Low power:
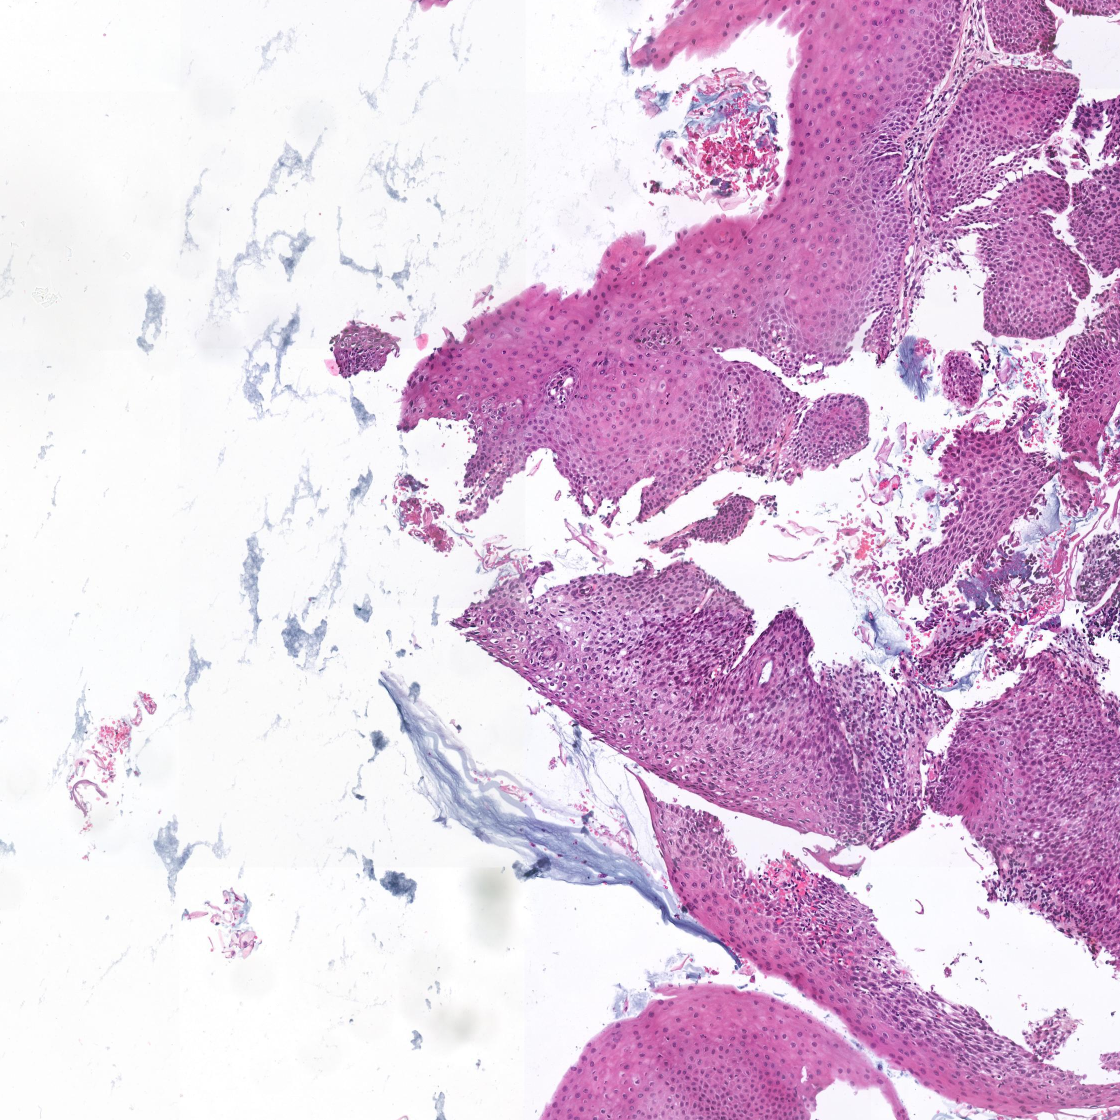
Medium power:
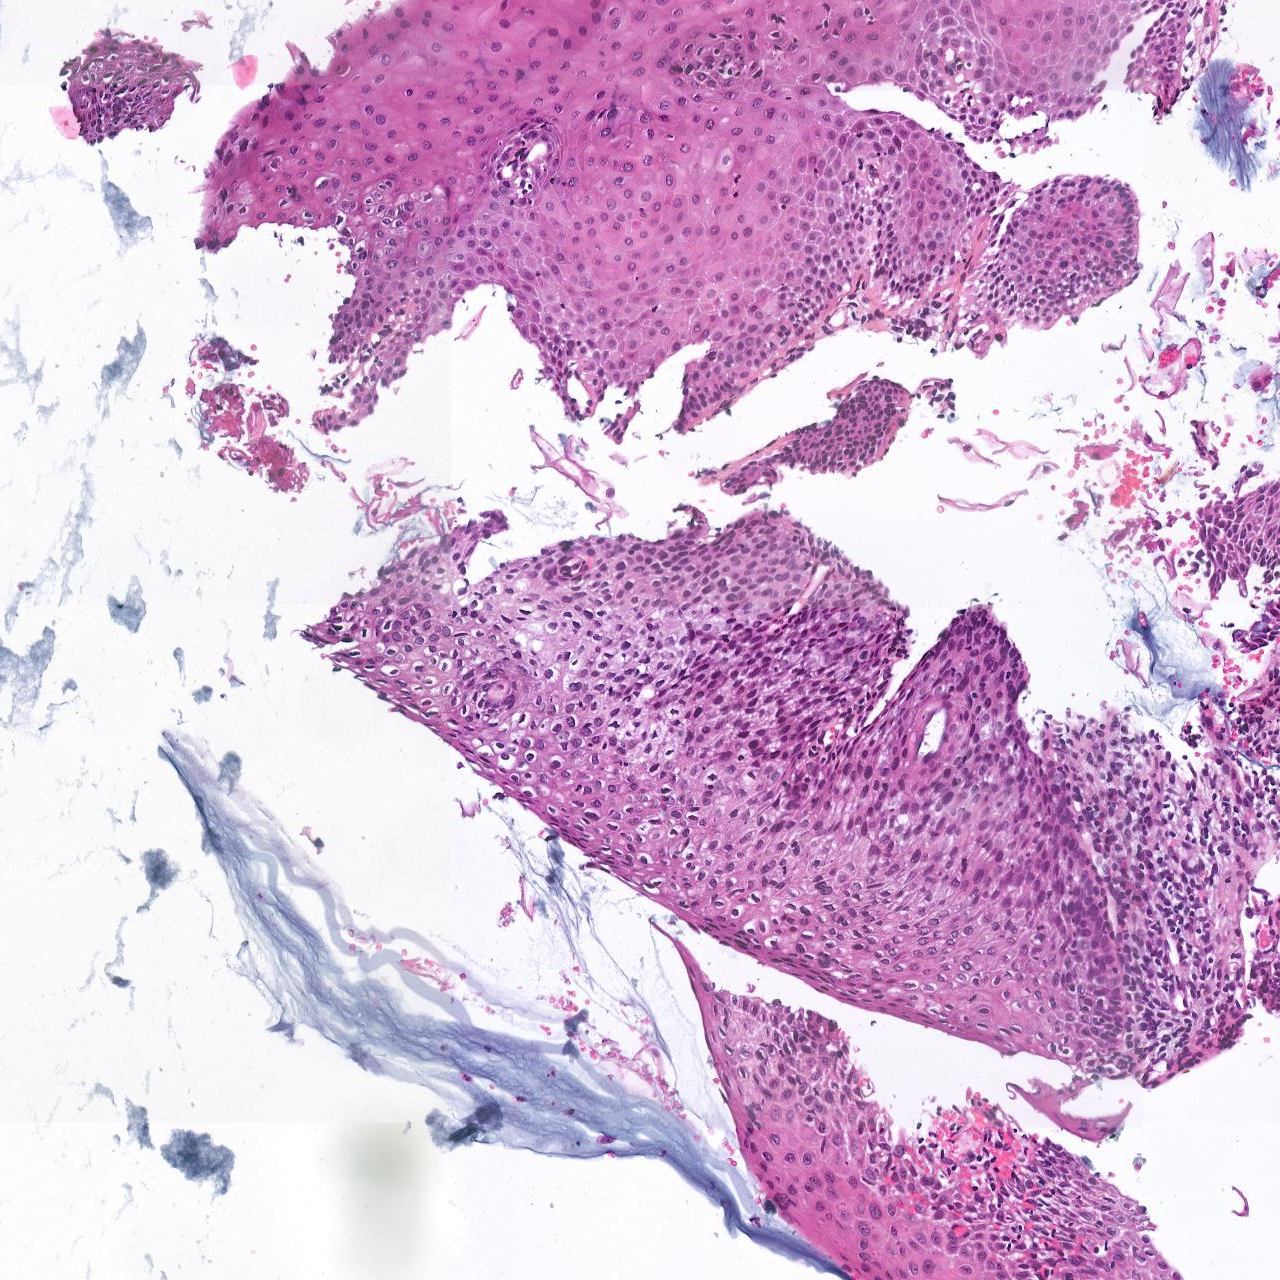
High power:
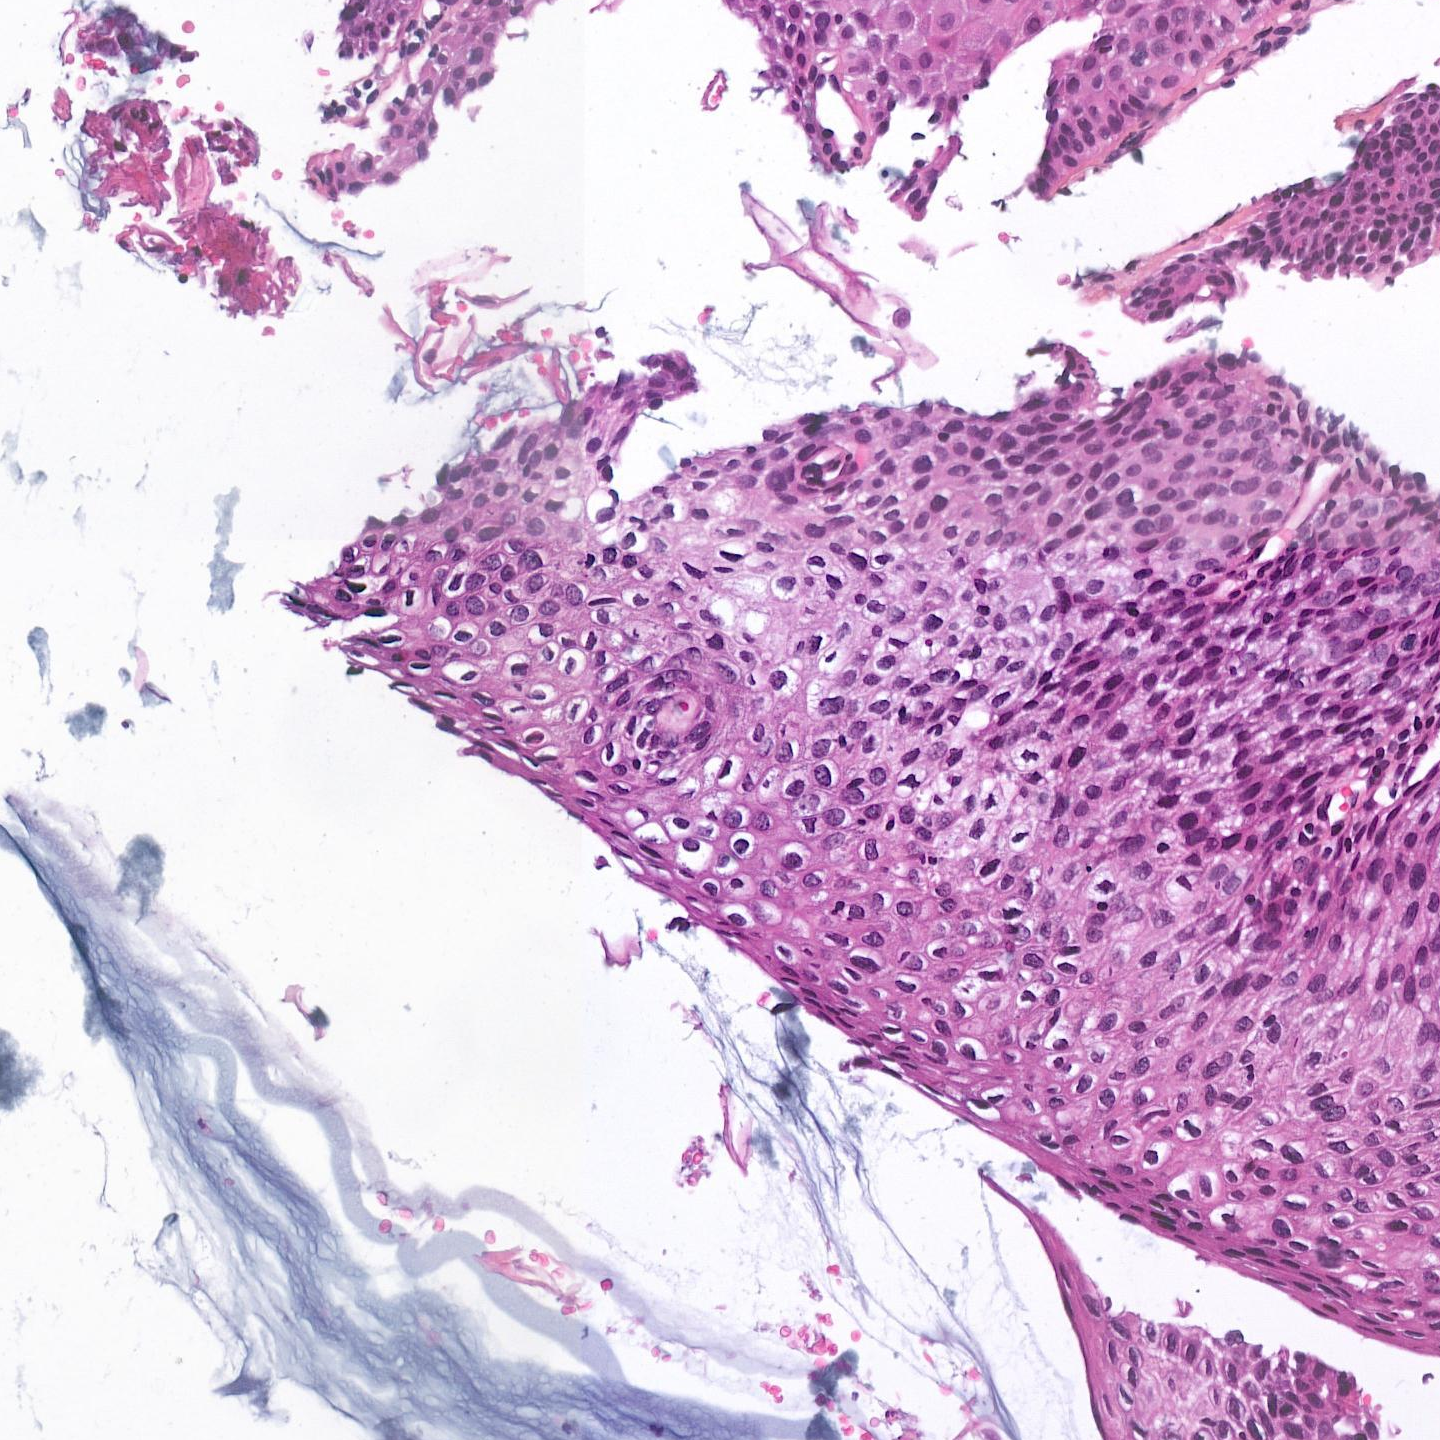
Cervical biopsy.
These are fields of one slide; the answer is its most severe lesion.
Slide grade: low-grade squamous intraepithelial lesion.